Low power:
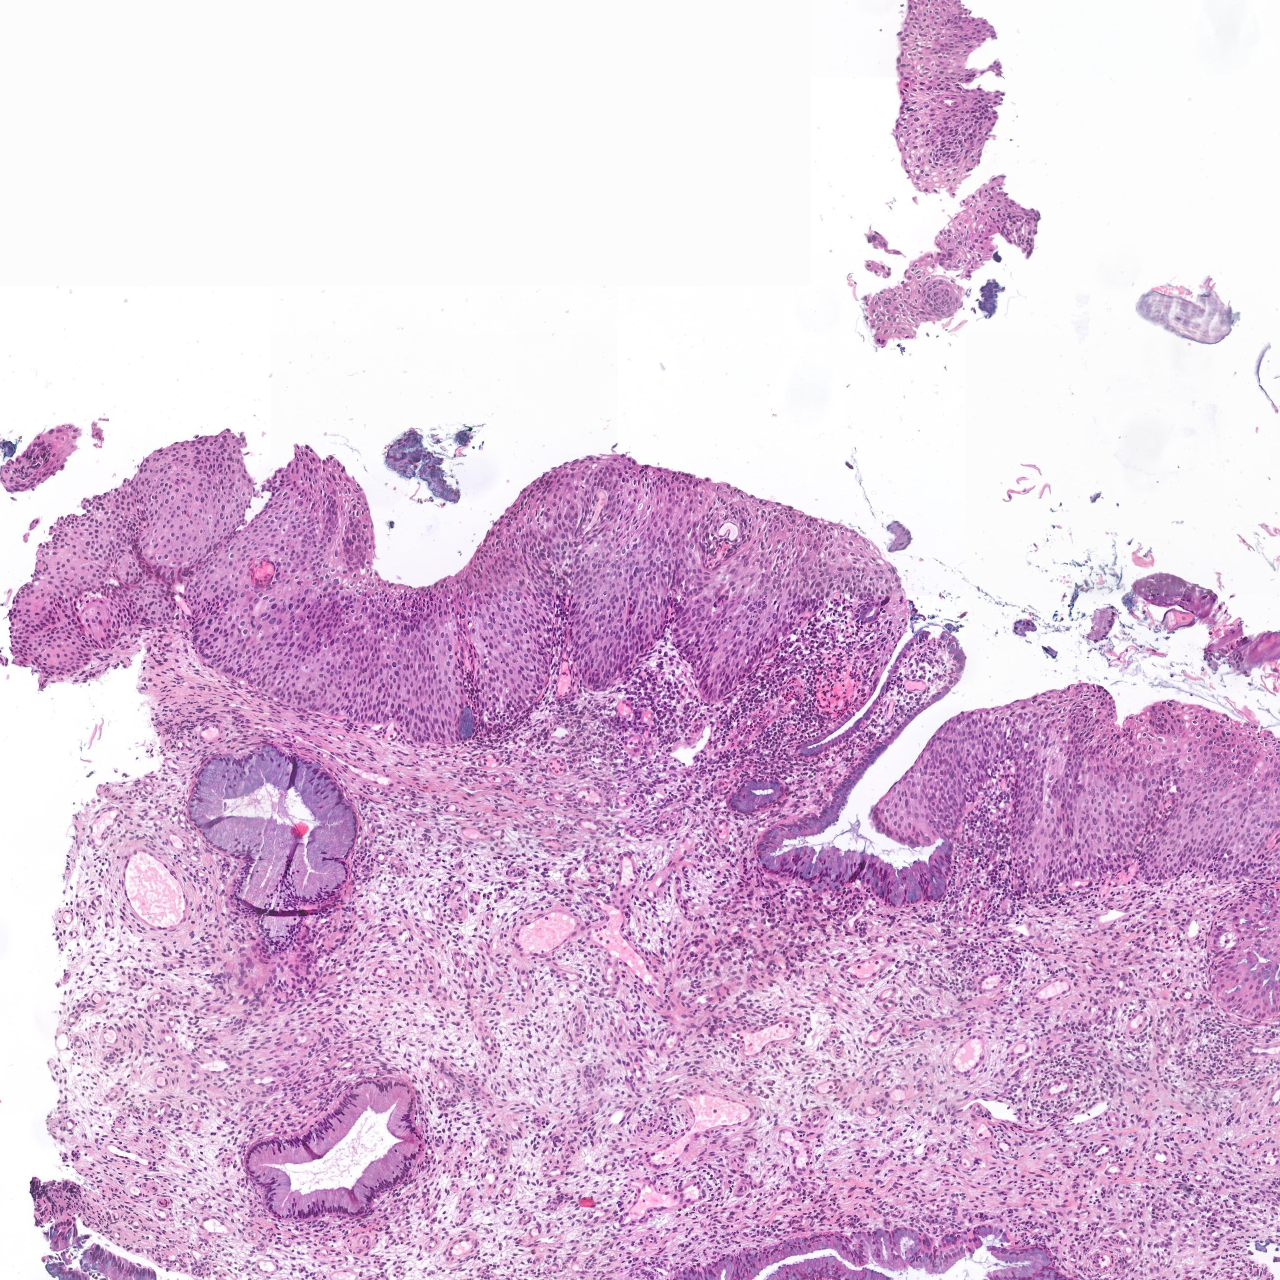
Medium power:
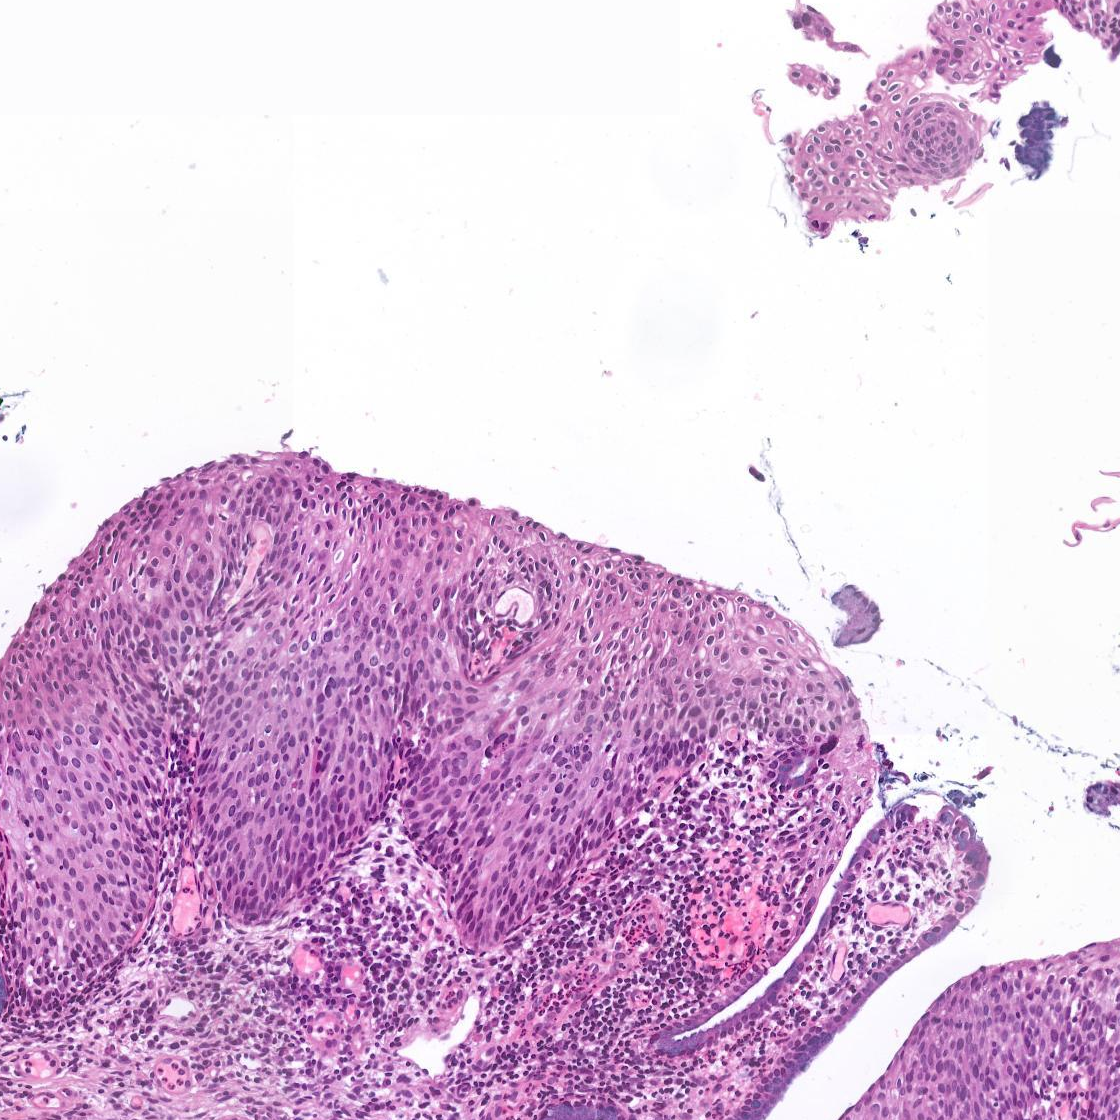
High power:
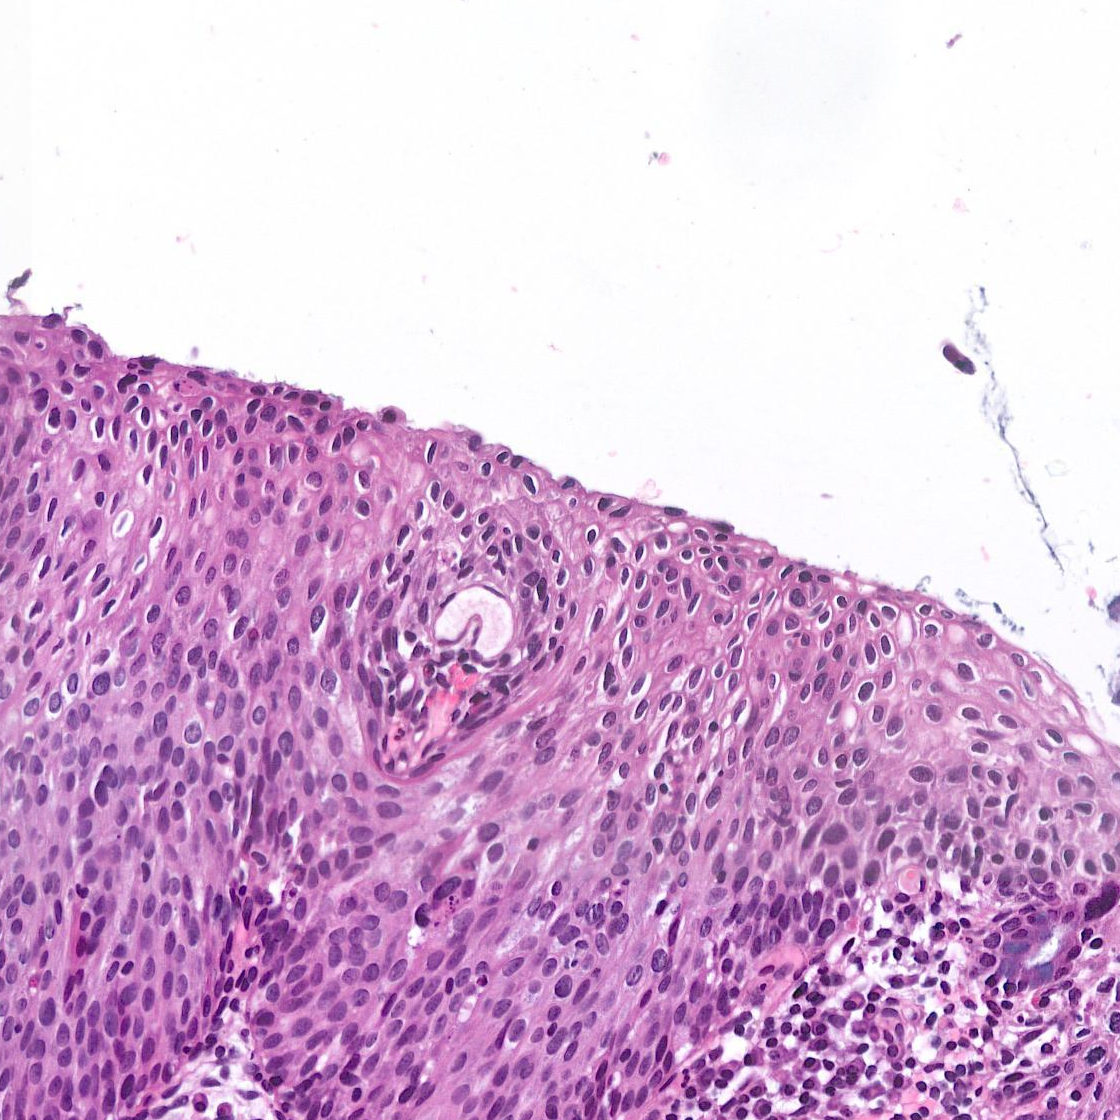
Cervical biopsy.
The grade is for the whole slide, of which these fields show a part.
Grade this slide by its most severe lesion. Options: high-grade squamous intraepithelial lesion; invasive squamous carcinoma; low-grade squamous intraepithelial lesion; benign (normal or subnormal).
Low-grade squamous intraepithelial lesion.